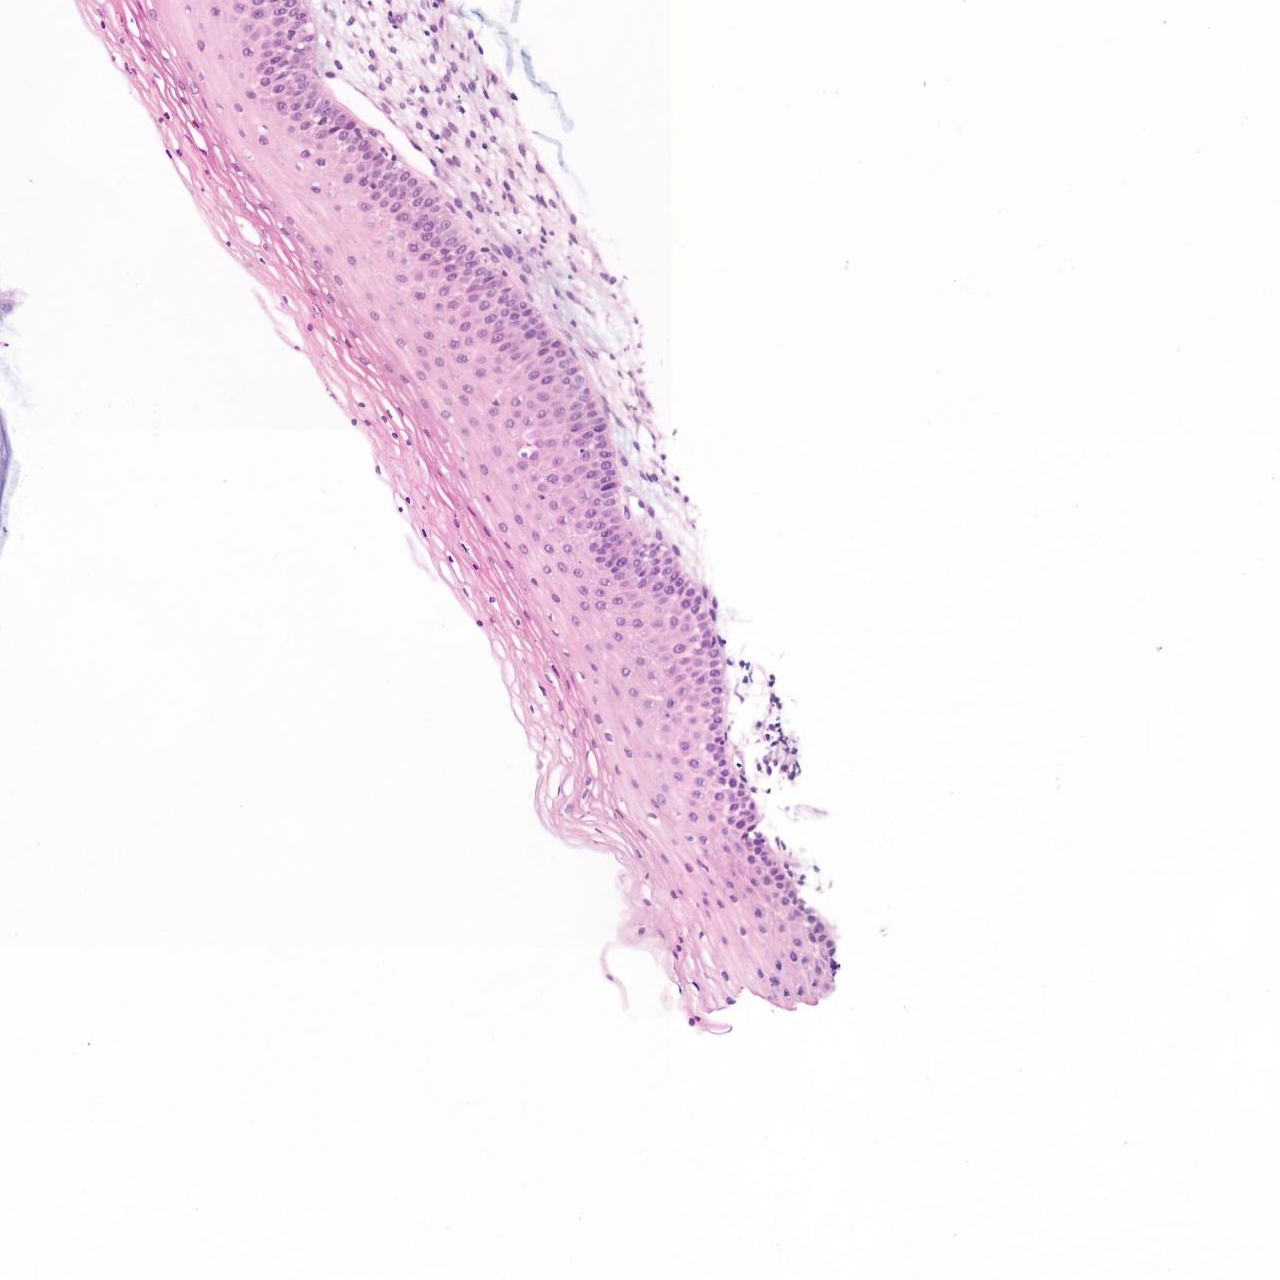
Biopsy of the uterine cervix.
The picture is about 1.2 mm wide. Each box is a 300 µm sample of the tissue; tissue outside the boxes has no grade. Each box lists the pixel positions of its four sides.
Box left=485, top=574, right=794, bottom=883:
Benign.
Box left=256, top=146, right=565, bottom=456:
Benign.